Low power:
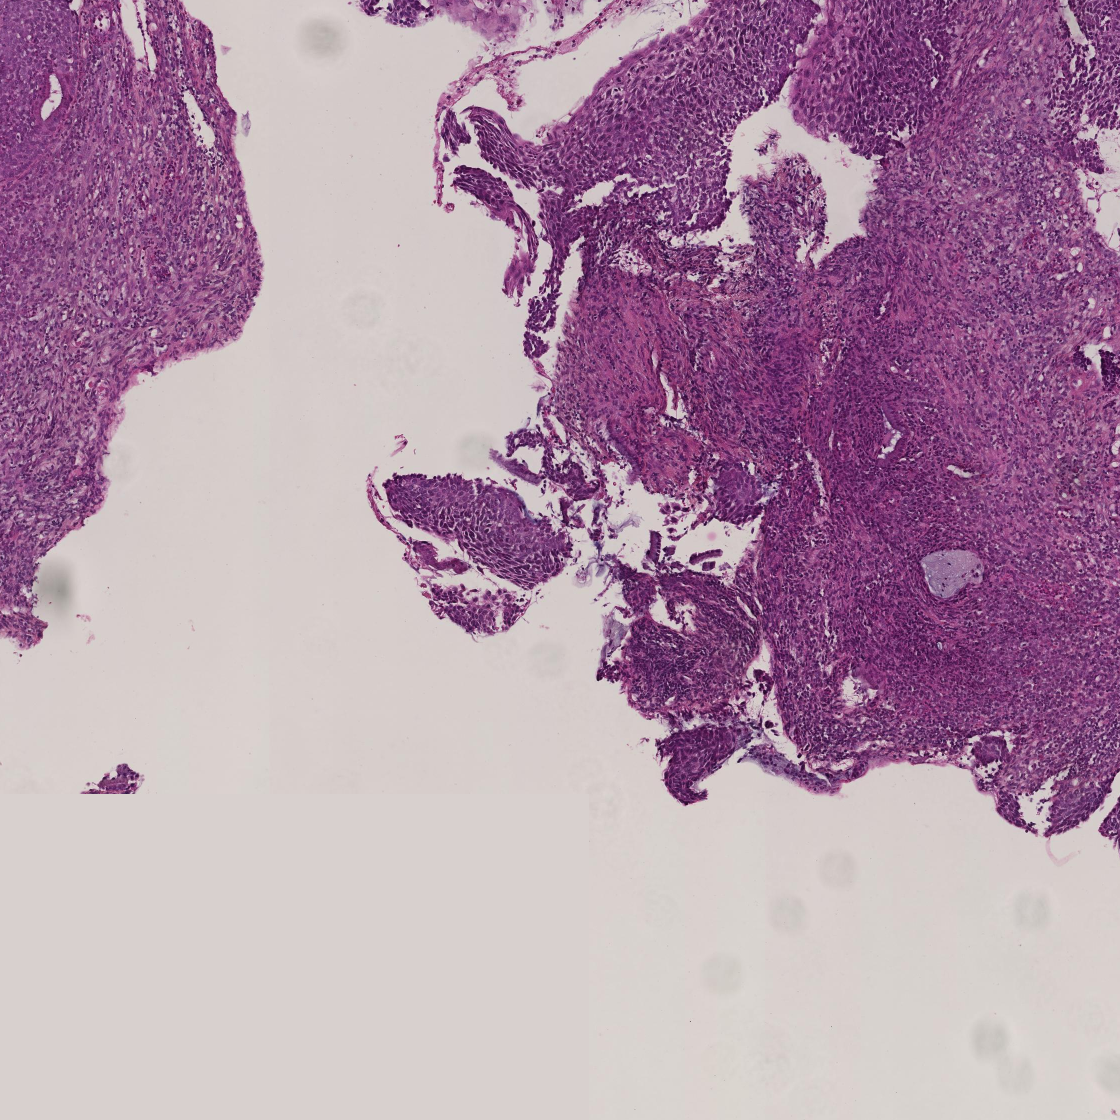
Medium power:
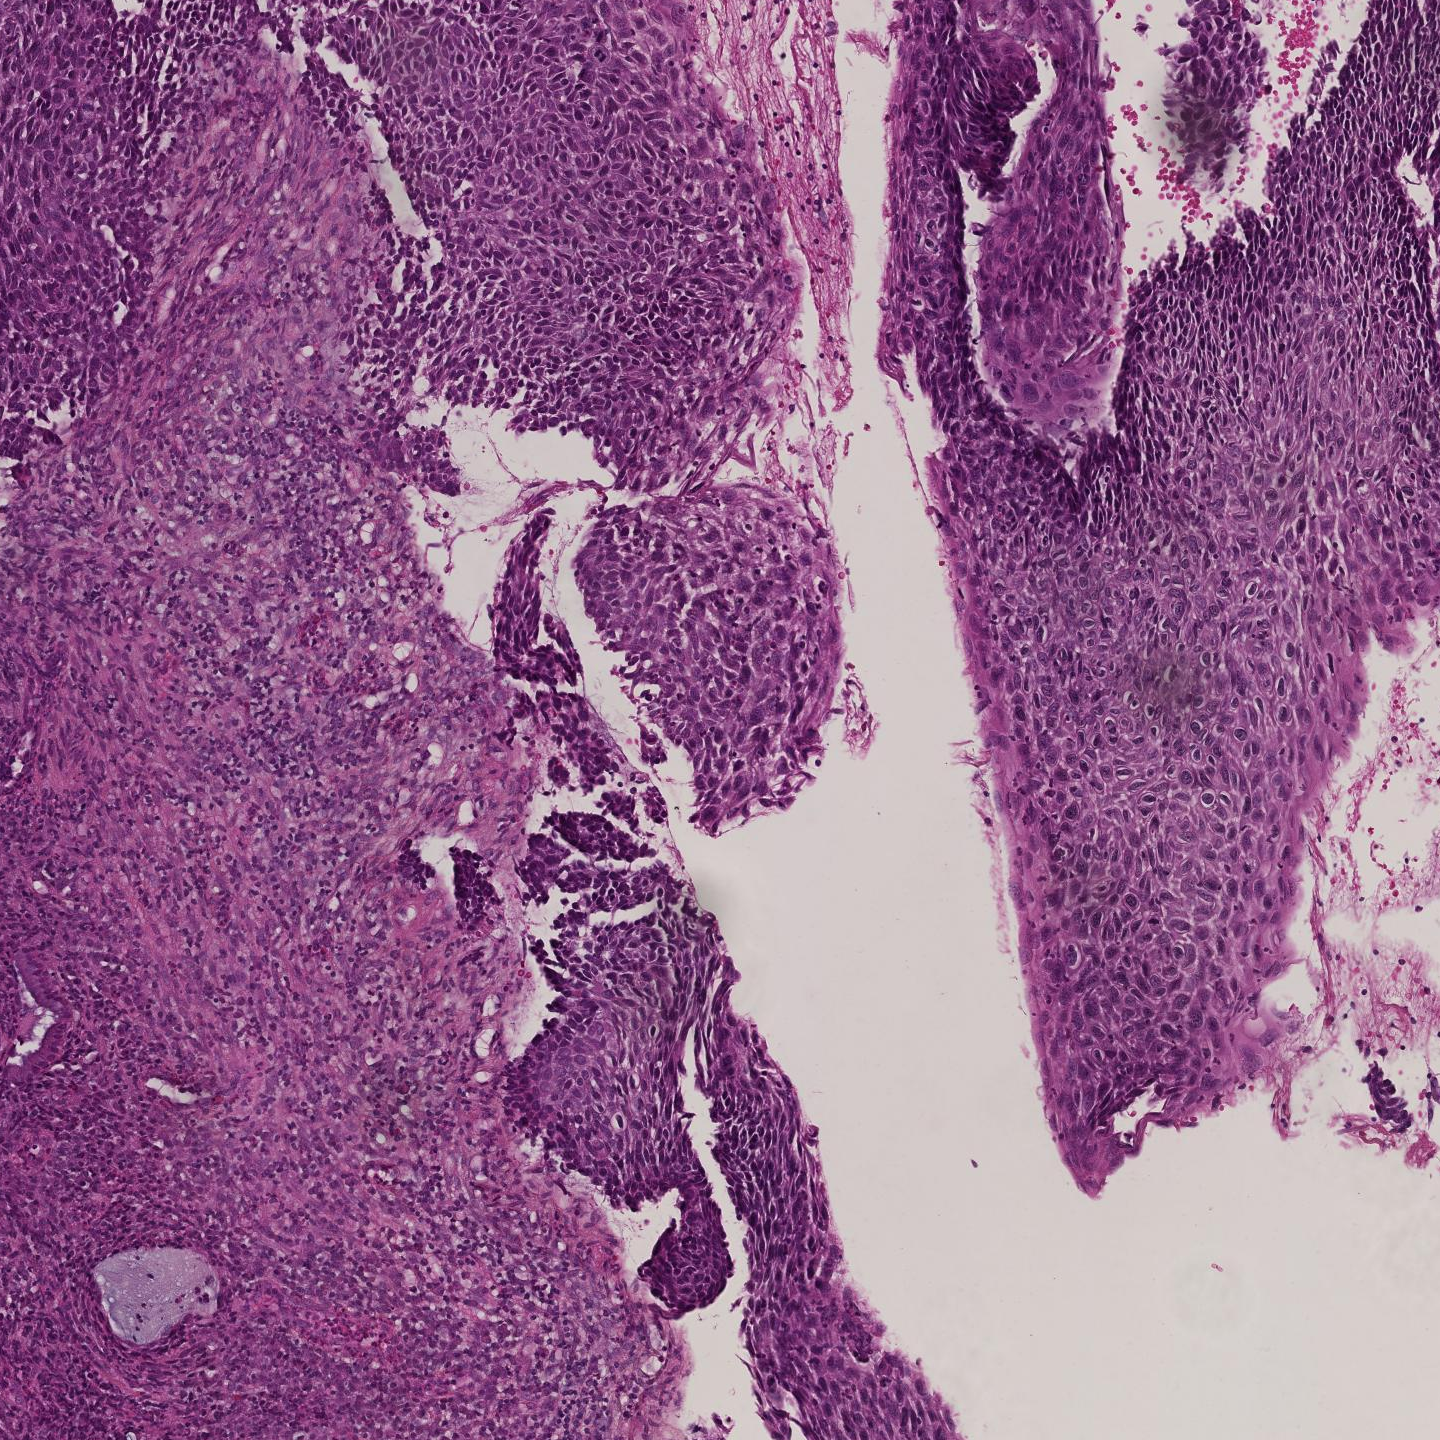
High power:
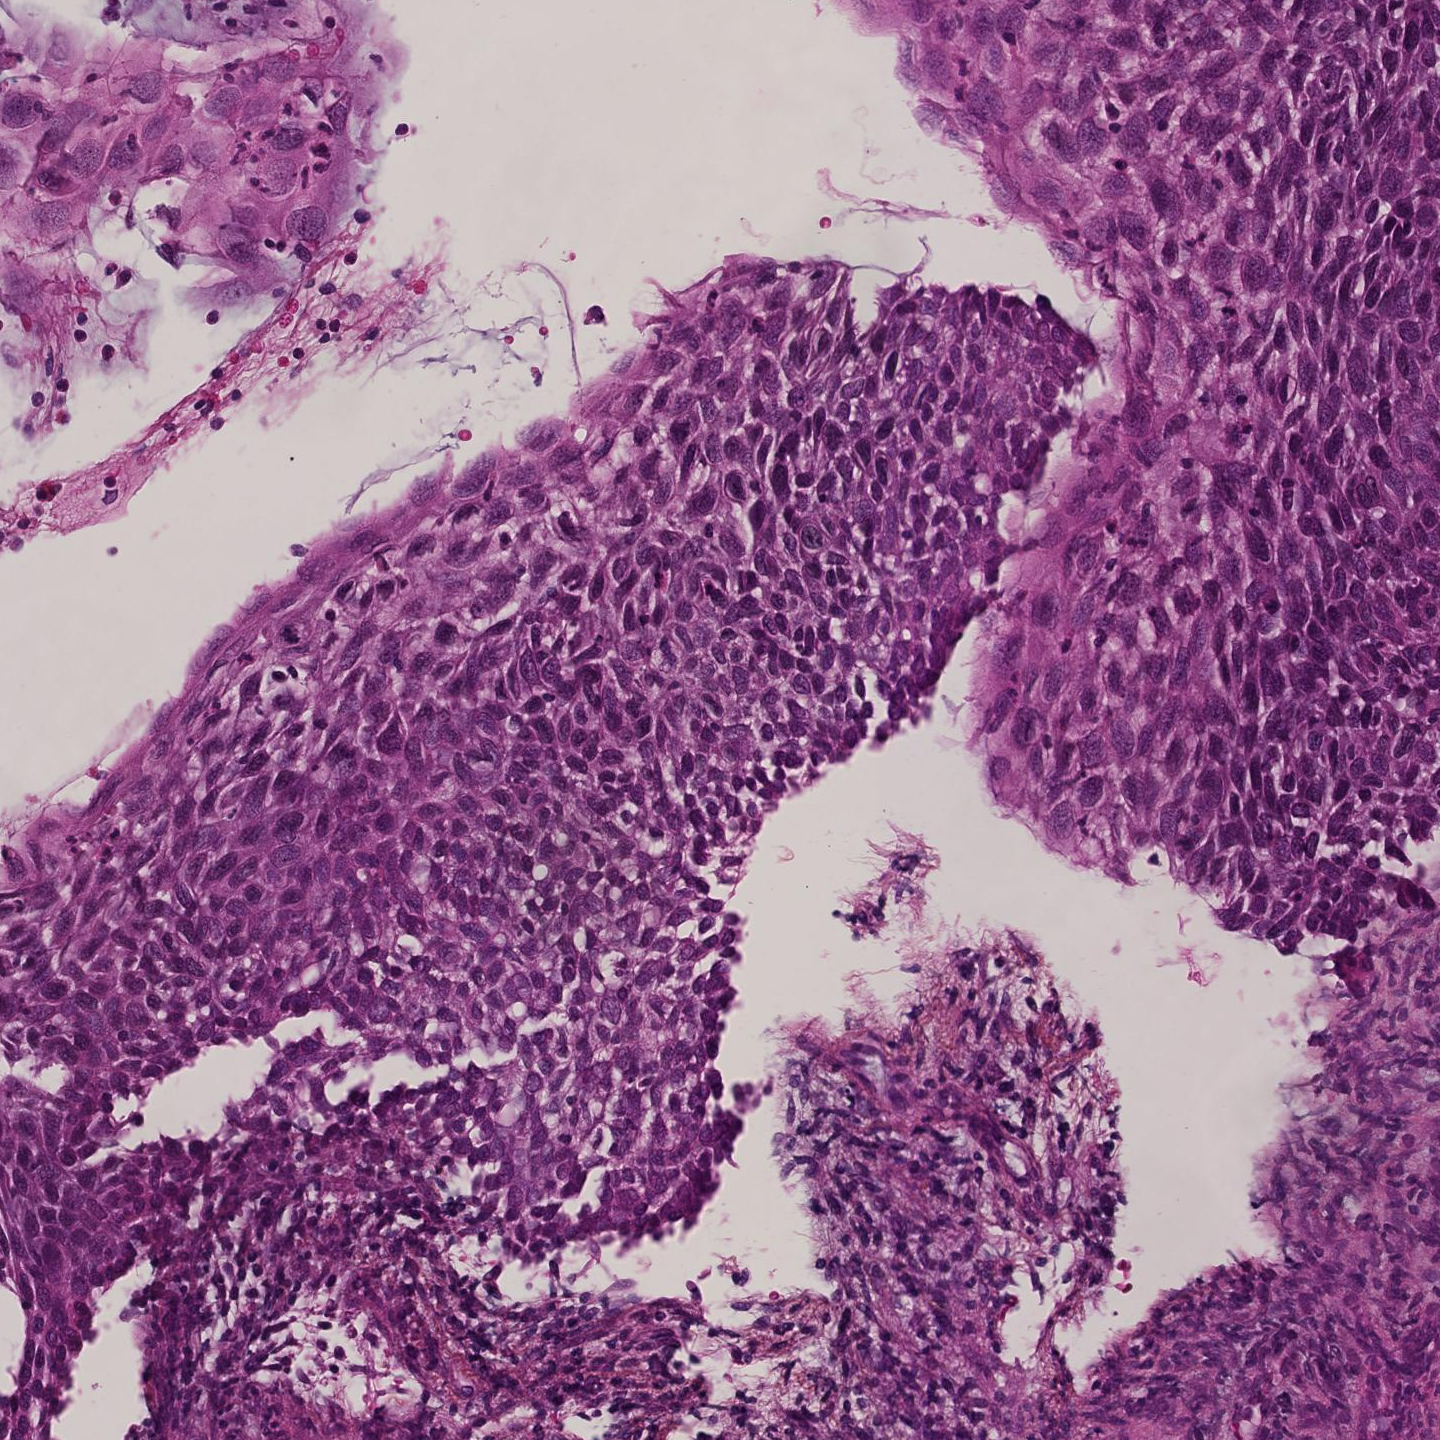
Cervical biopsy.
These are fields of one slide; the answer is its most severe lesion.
Most severe finding on the slide: HSIL (high-grade squamous intraepithelial lesion).